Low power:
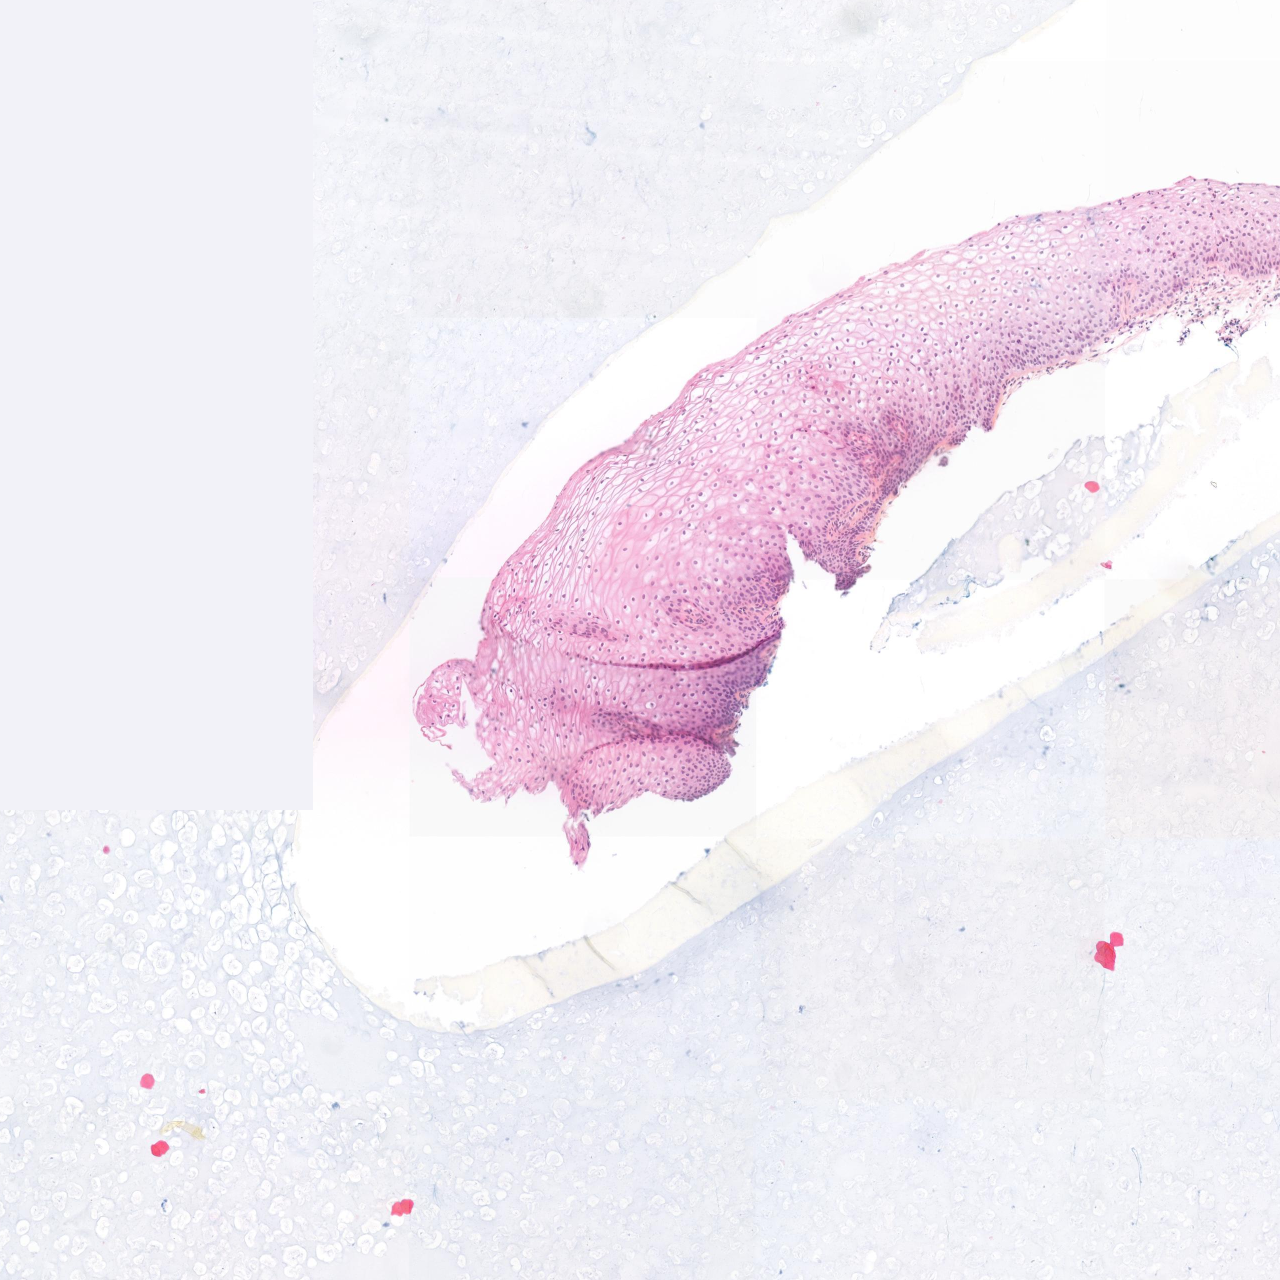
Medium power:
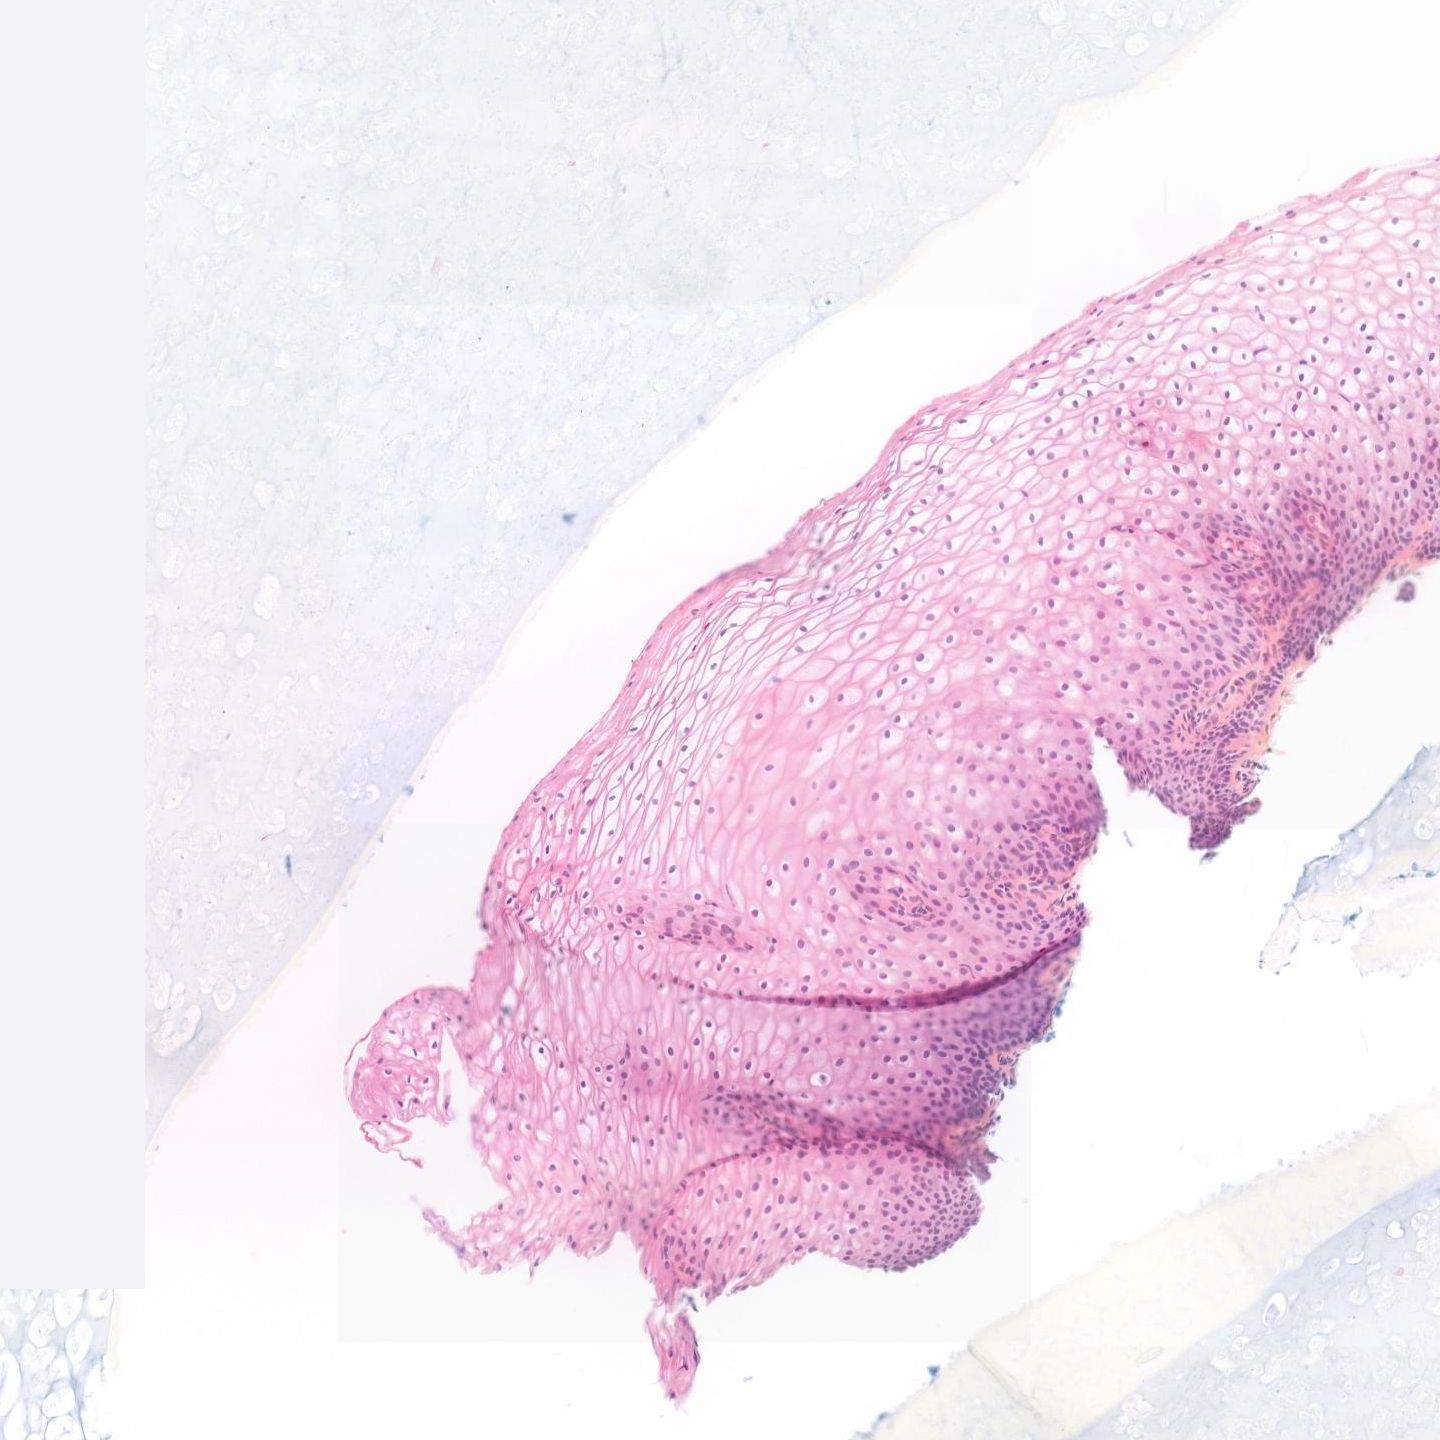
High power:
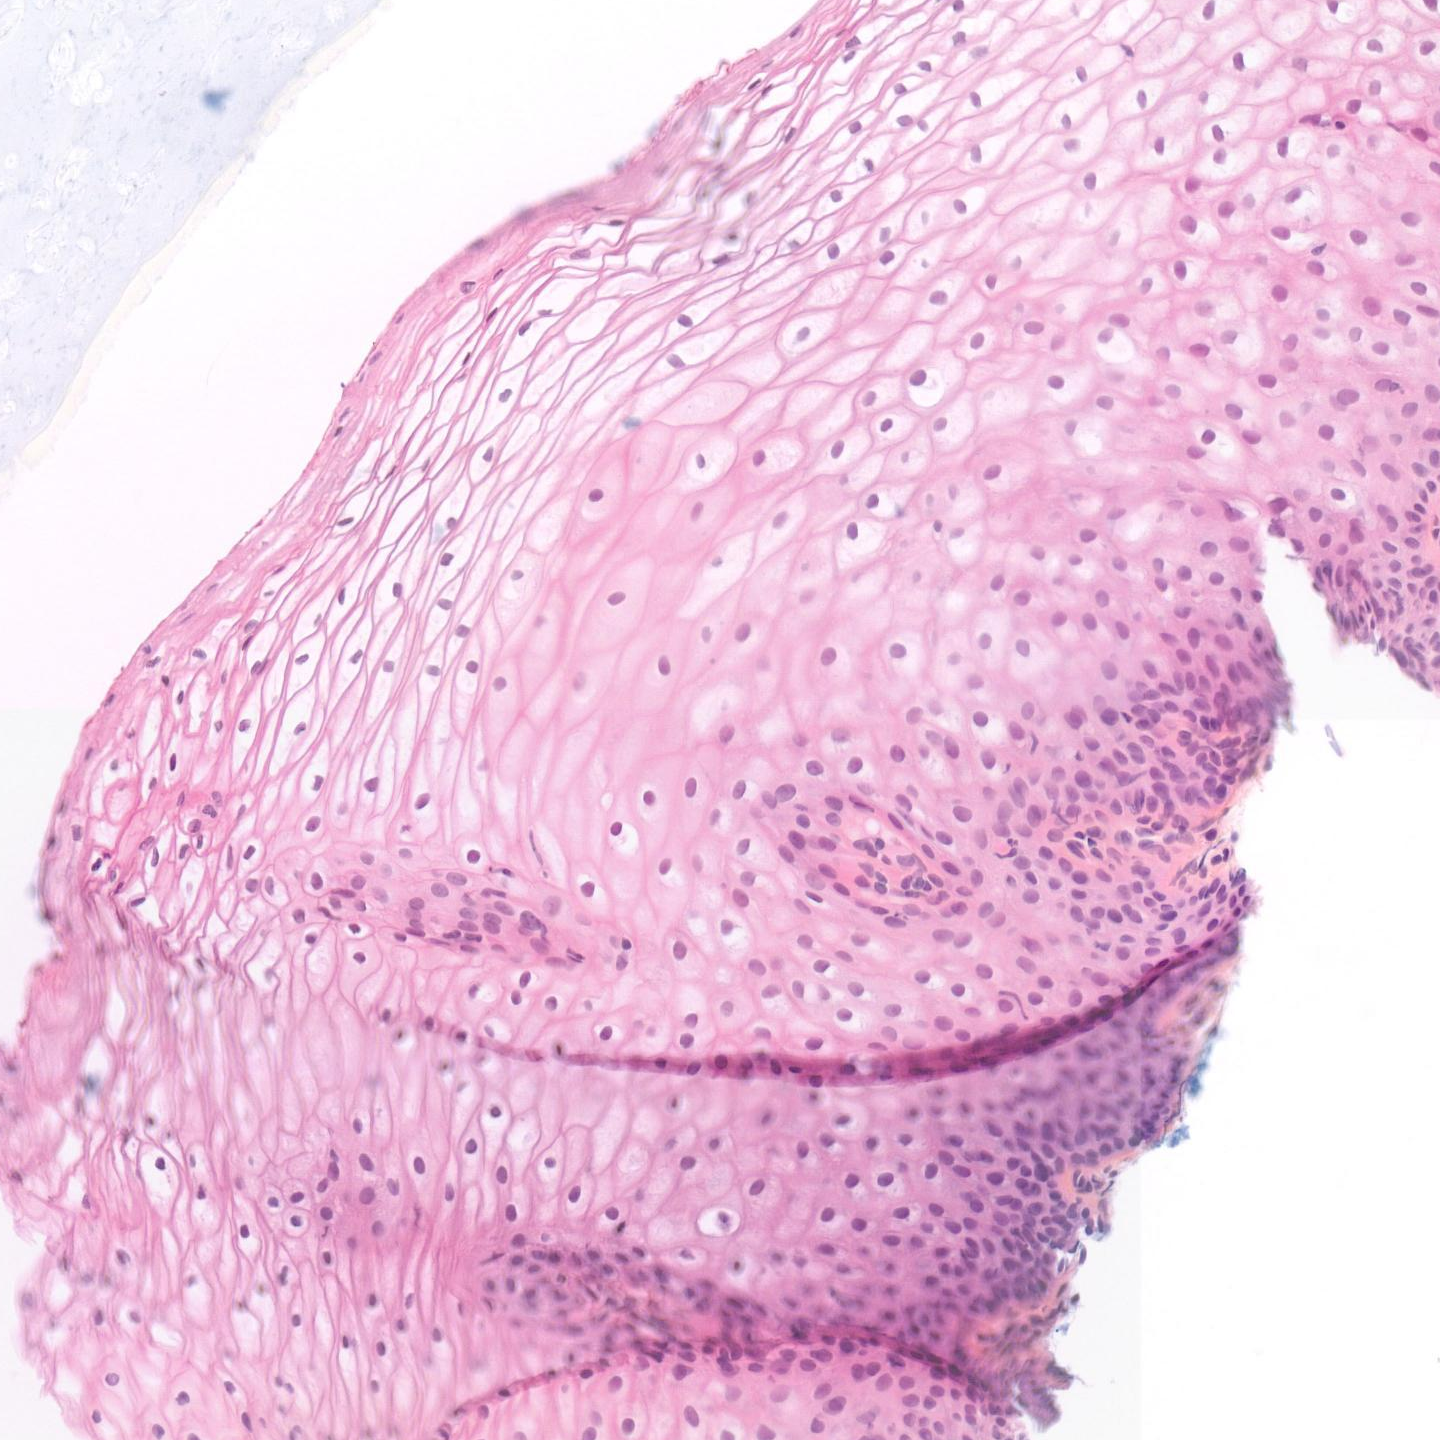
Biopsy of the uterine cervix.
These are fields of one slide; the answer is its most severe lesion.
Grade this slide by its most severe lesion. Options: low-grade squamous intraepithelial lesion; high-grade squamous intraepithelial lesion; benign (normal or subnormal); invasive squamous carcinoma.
Benign (normal or subnormal).